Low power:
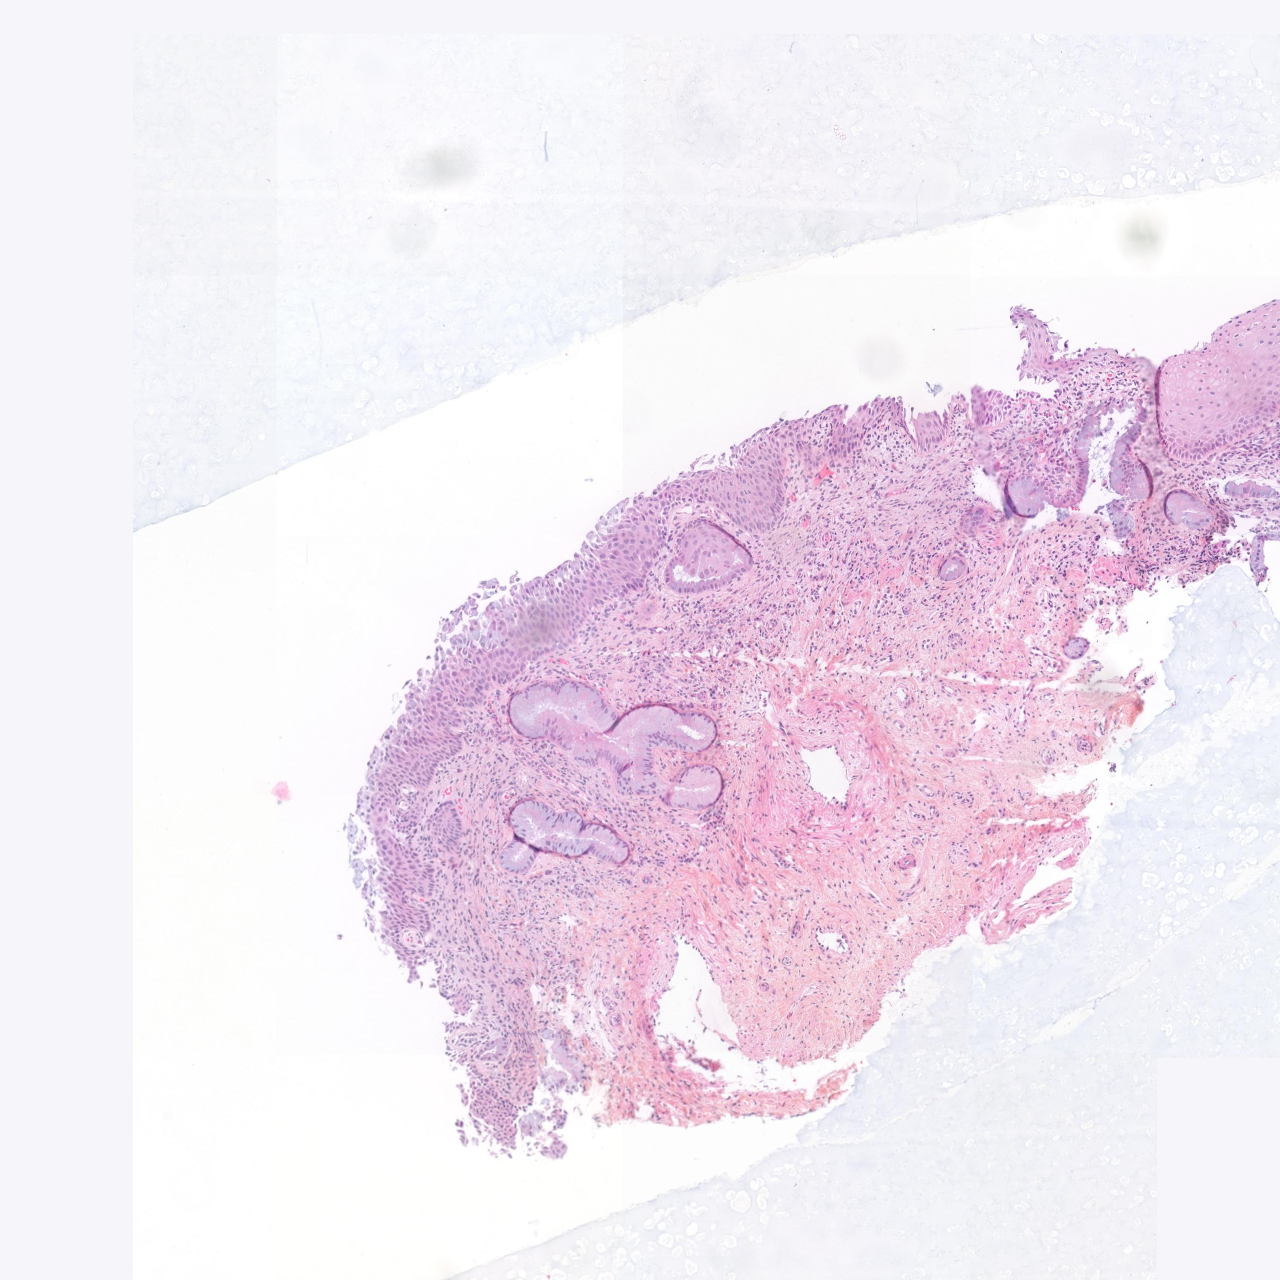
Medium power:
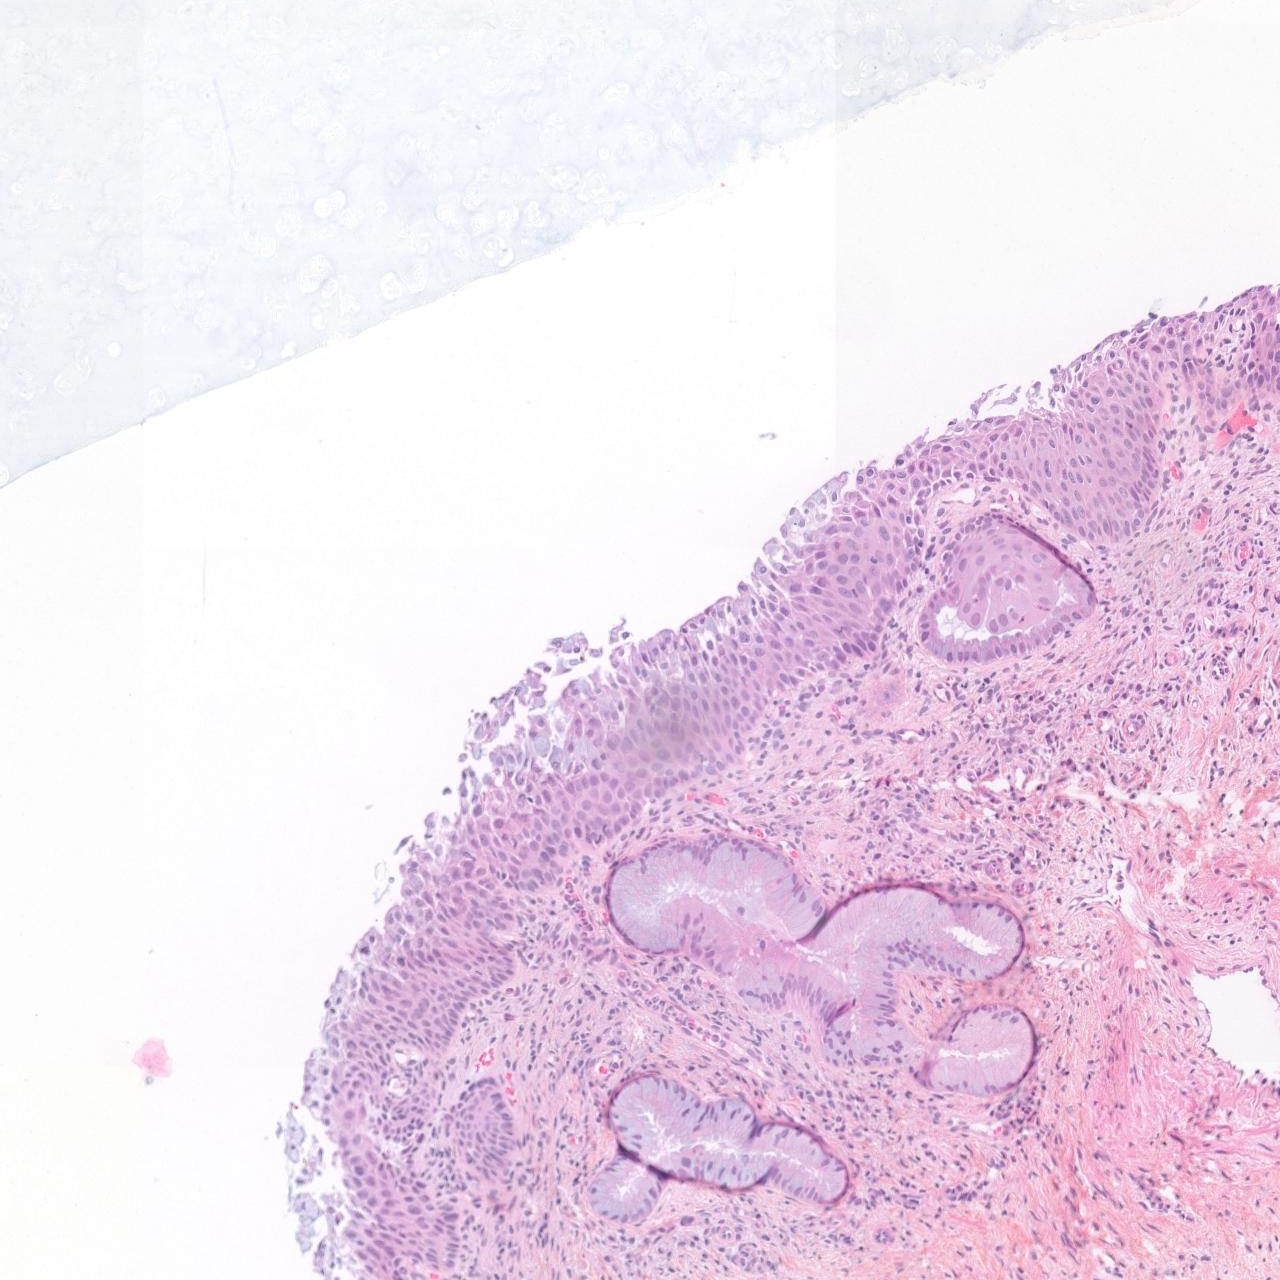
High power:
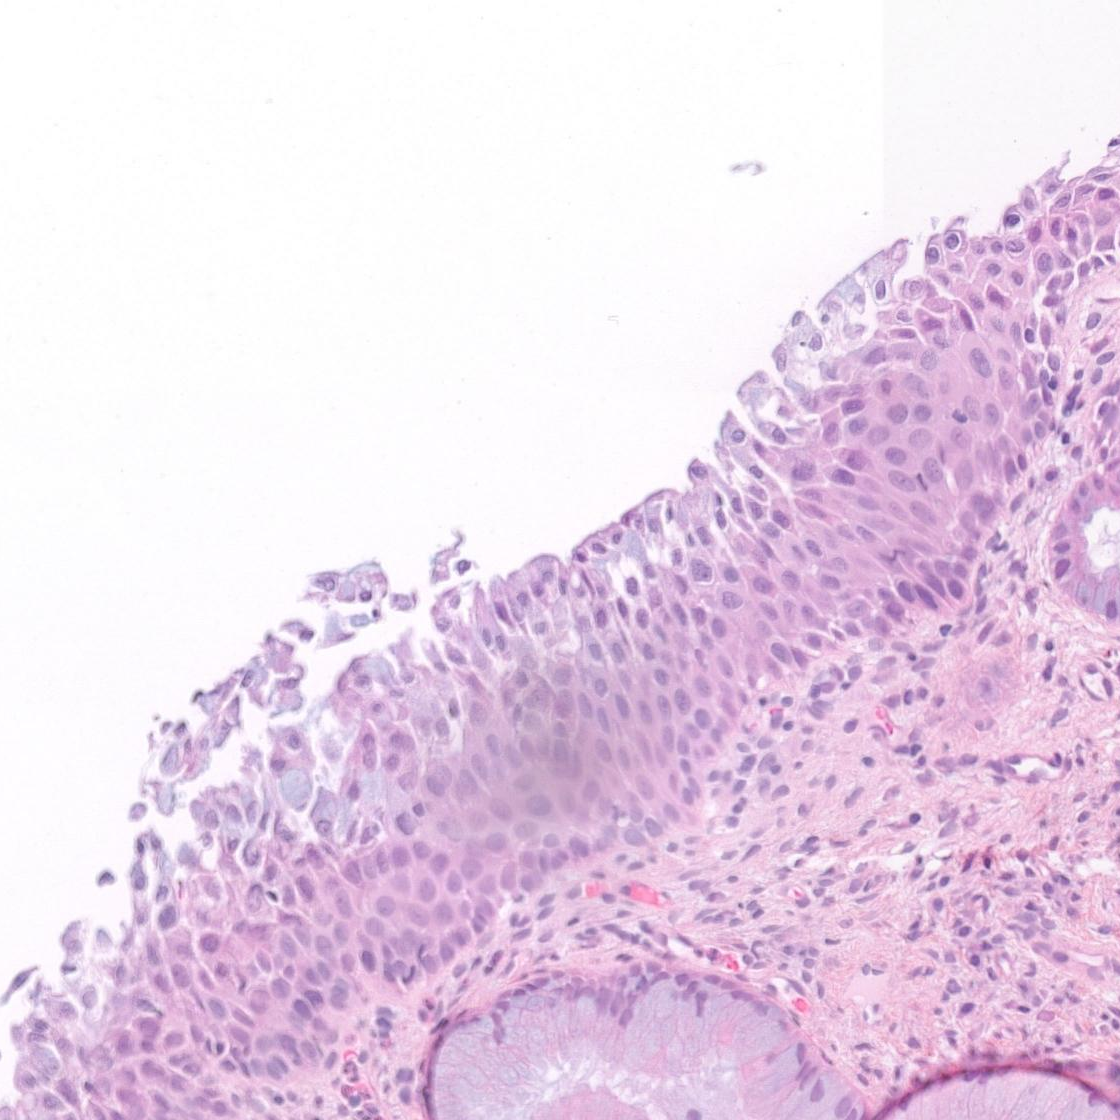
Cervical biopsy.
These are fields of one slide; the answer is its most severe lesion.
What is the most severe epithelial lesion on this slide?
Most severe finding on the slide: LSIL (low-grade squamous intraepithelial lesion).